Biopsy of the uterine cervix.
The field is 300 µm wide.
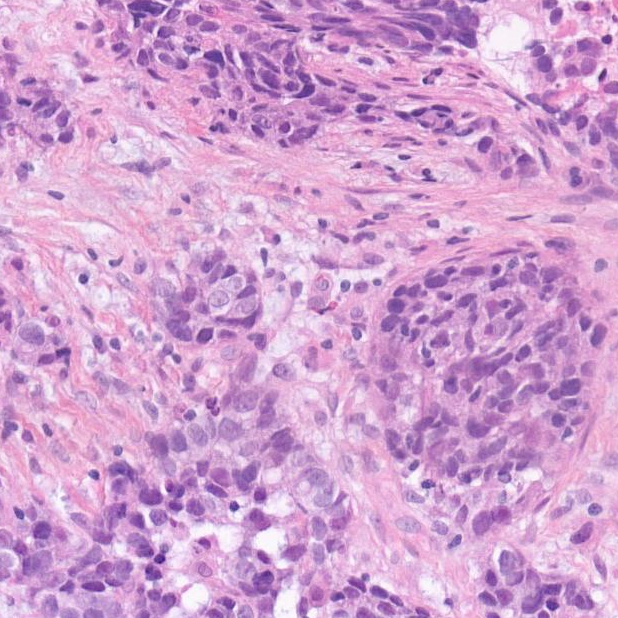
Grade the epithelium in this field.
Invasive squamous carcinoma.